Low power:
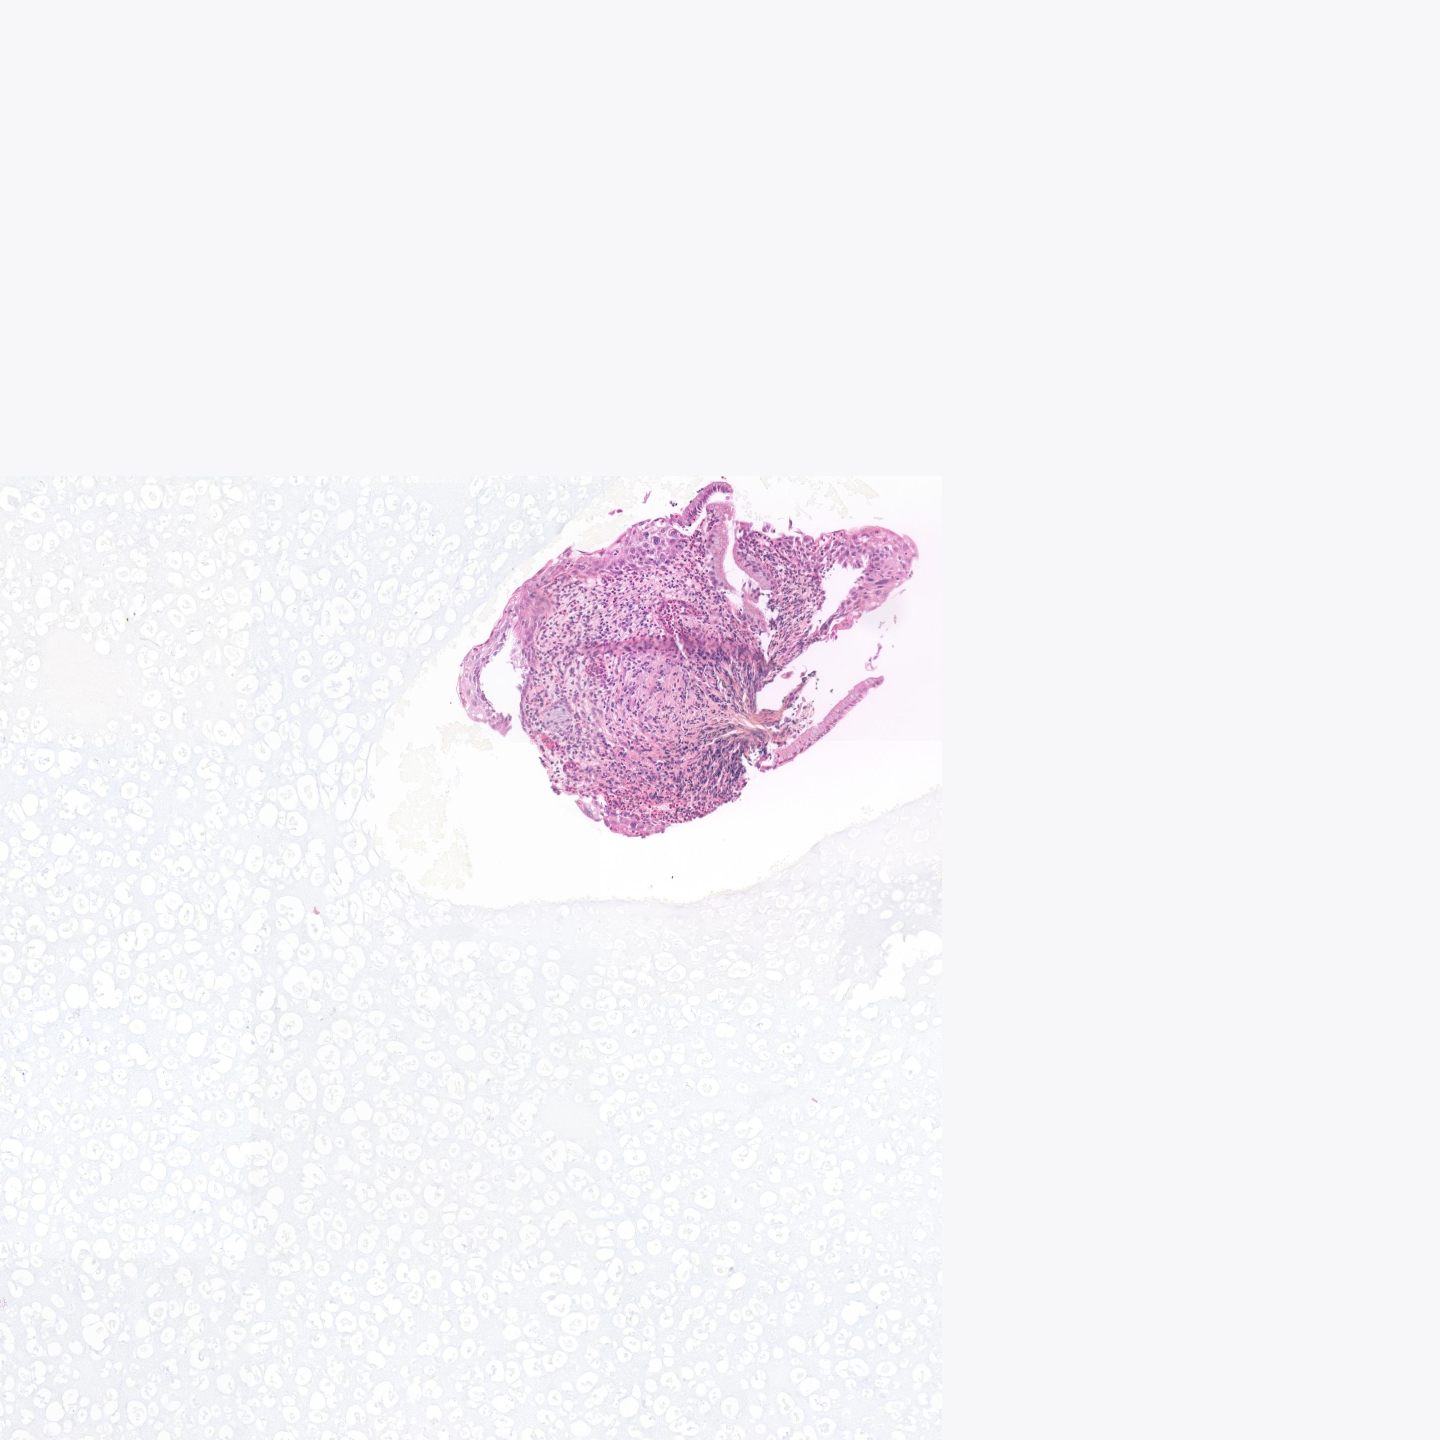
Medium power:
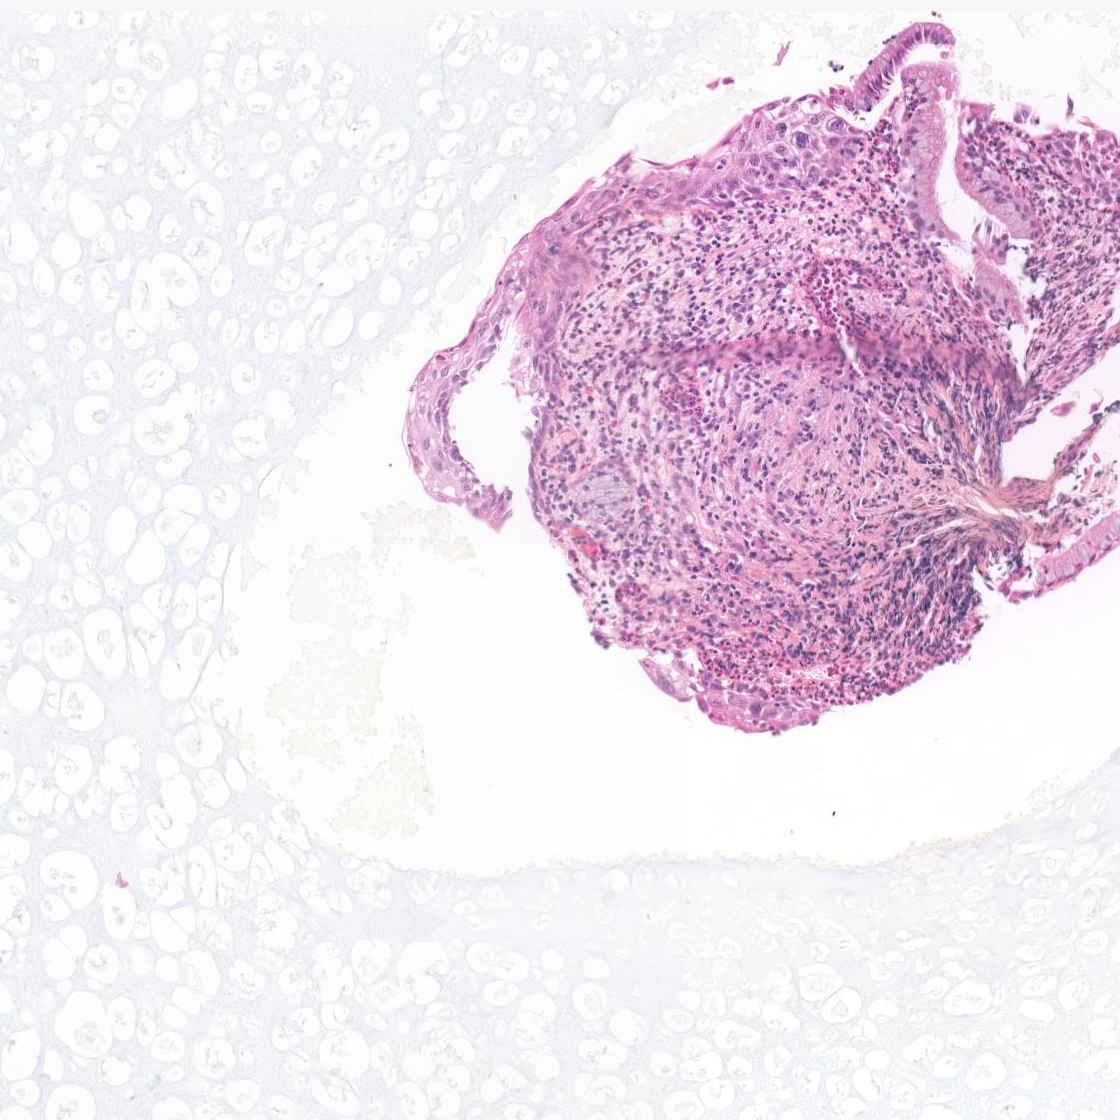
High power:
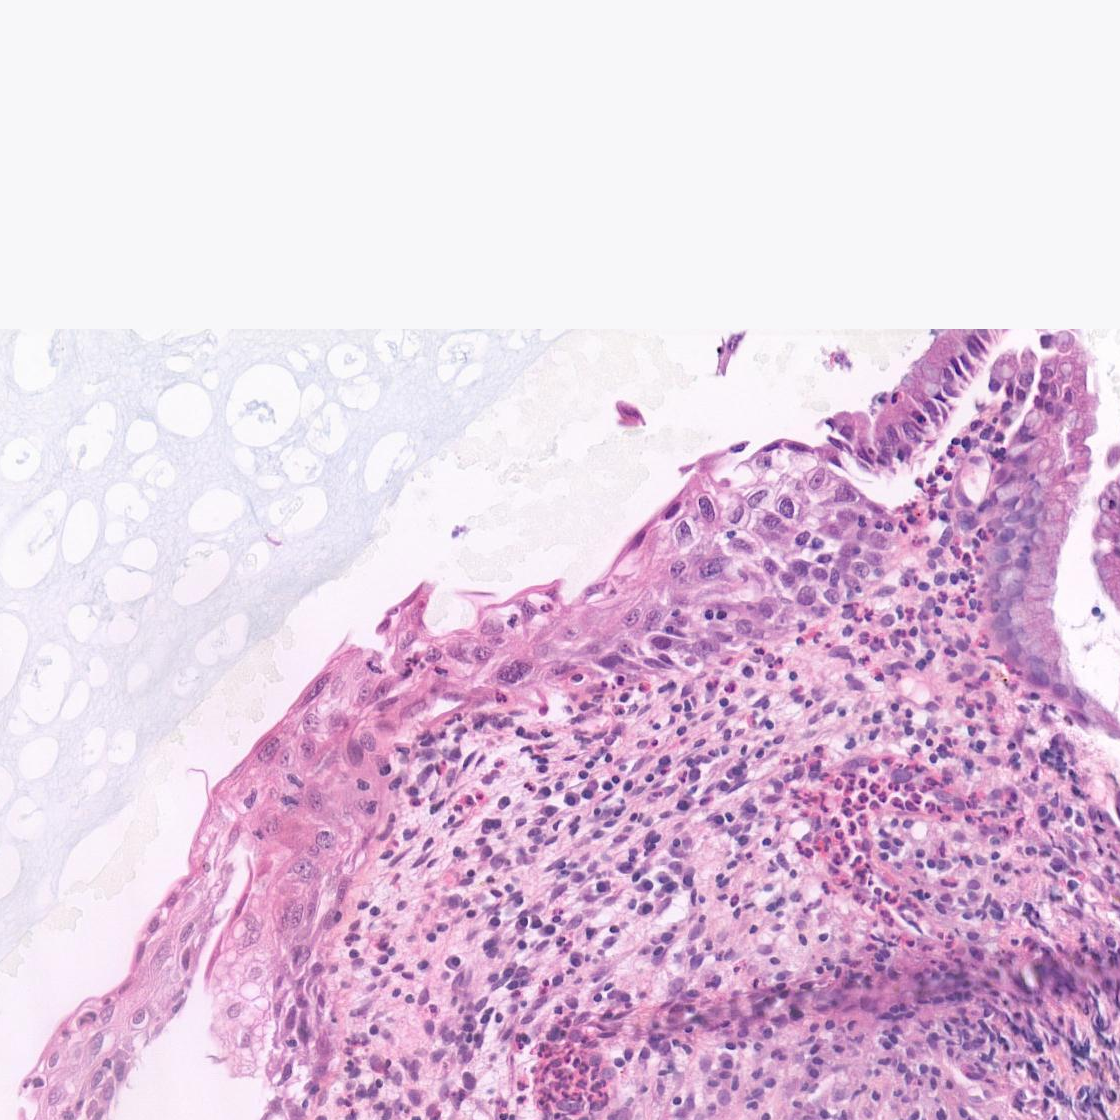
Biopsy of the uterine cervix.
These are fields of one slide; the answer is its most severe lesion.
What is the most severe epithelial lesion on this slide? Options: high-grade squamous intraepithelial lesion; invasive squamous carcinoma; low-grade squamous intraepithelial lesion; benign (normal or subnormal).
Low-grade squamous intraepithelial lesion.